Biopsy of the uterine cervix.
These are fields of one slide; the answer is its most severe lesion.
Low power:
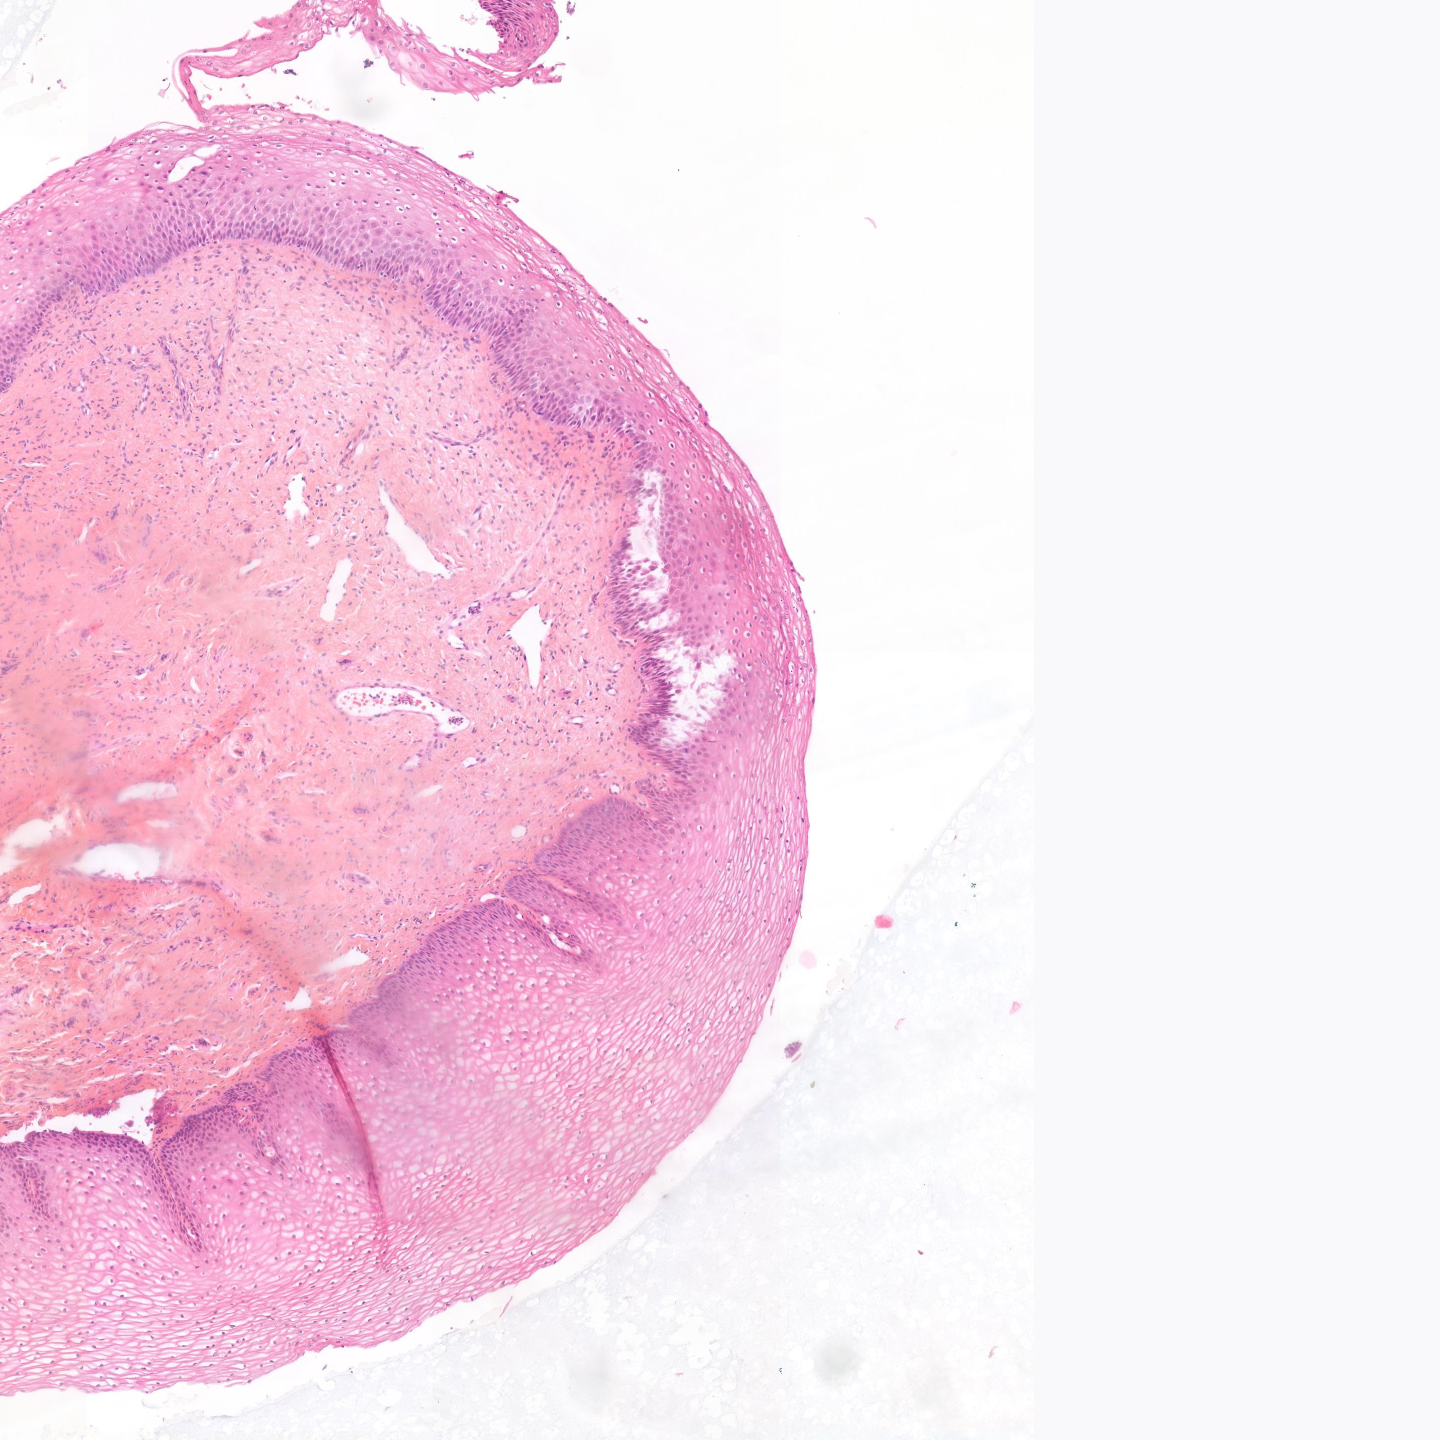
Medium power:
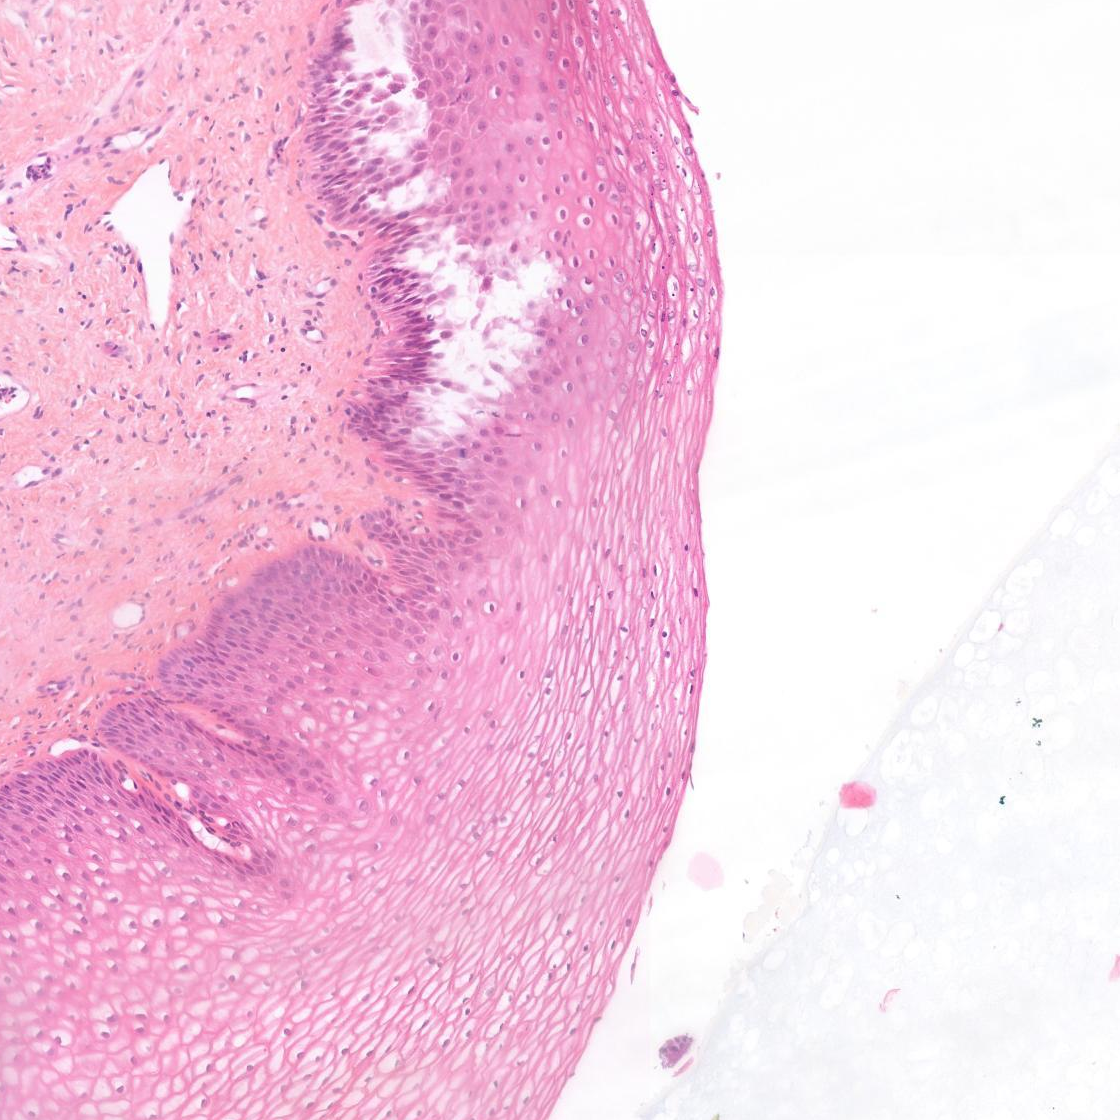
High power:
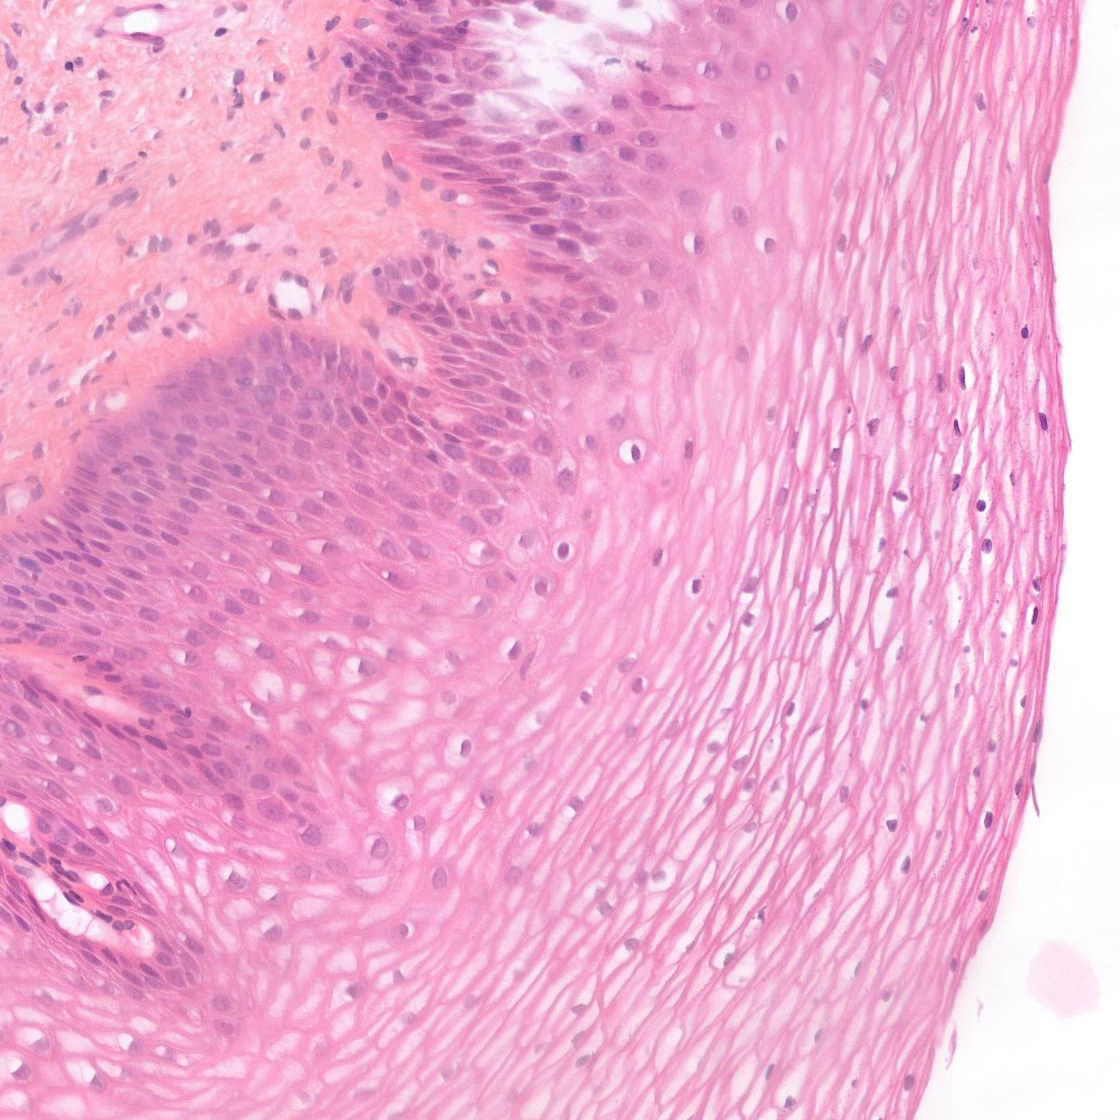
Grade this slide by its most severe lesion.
Slide grade: benign.